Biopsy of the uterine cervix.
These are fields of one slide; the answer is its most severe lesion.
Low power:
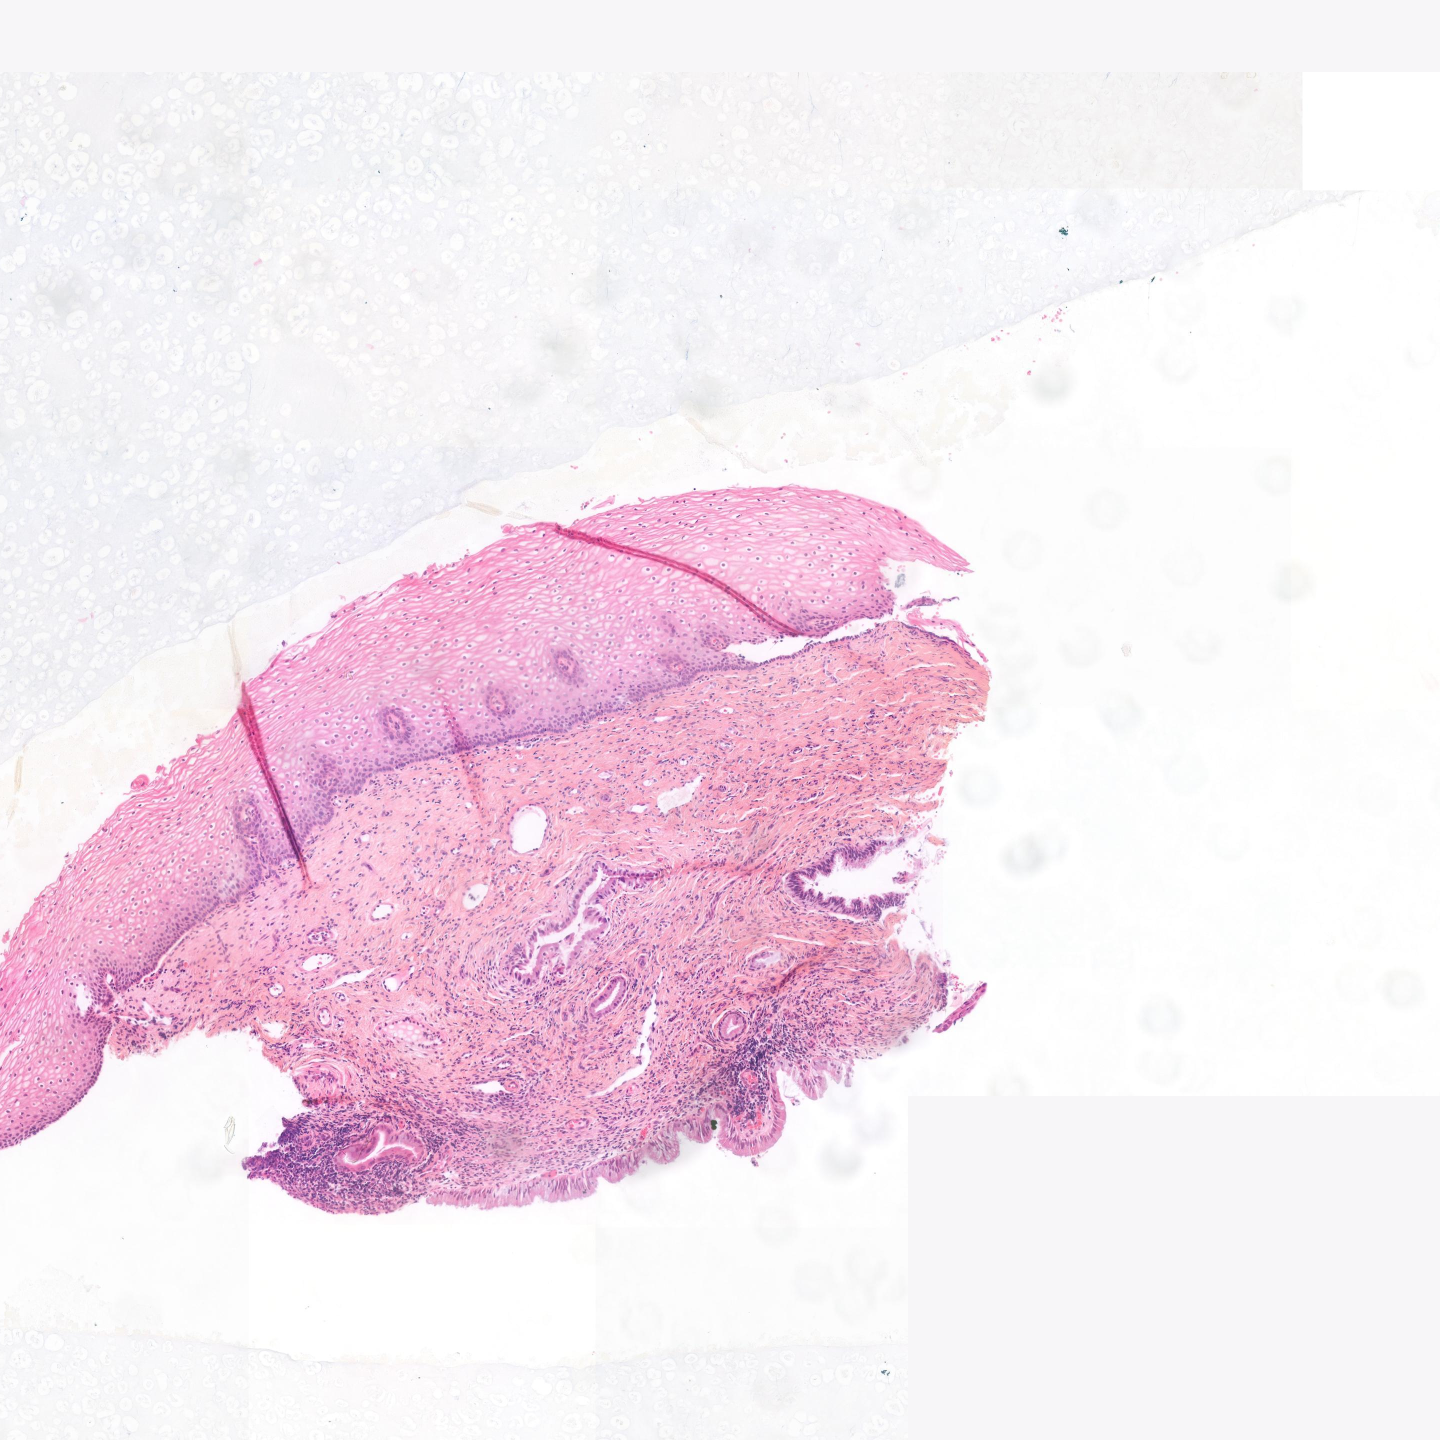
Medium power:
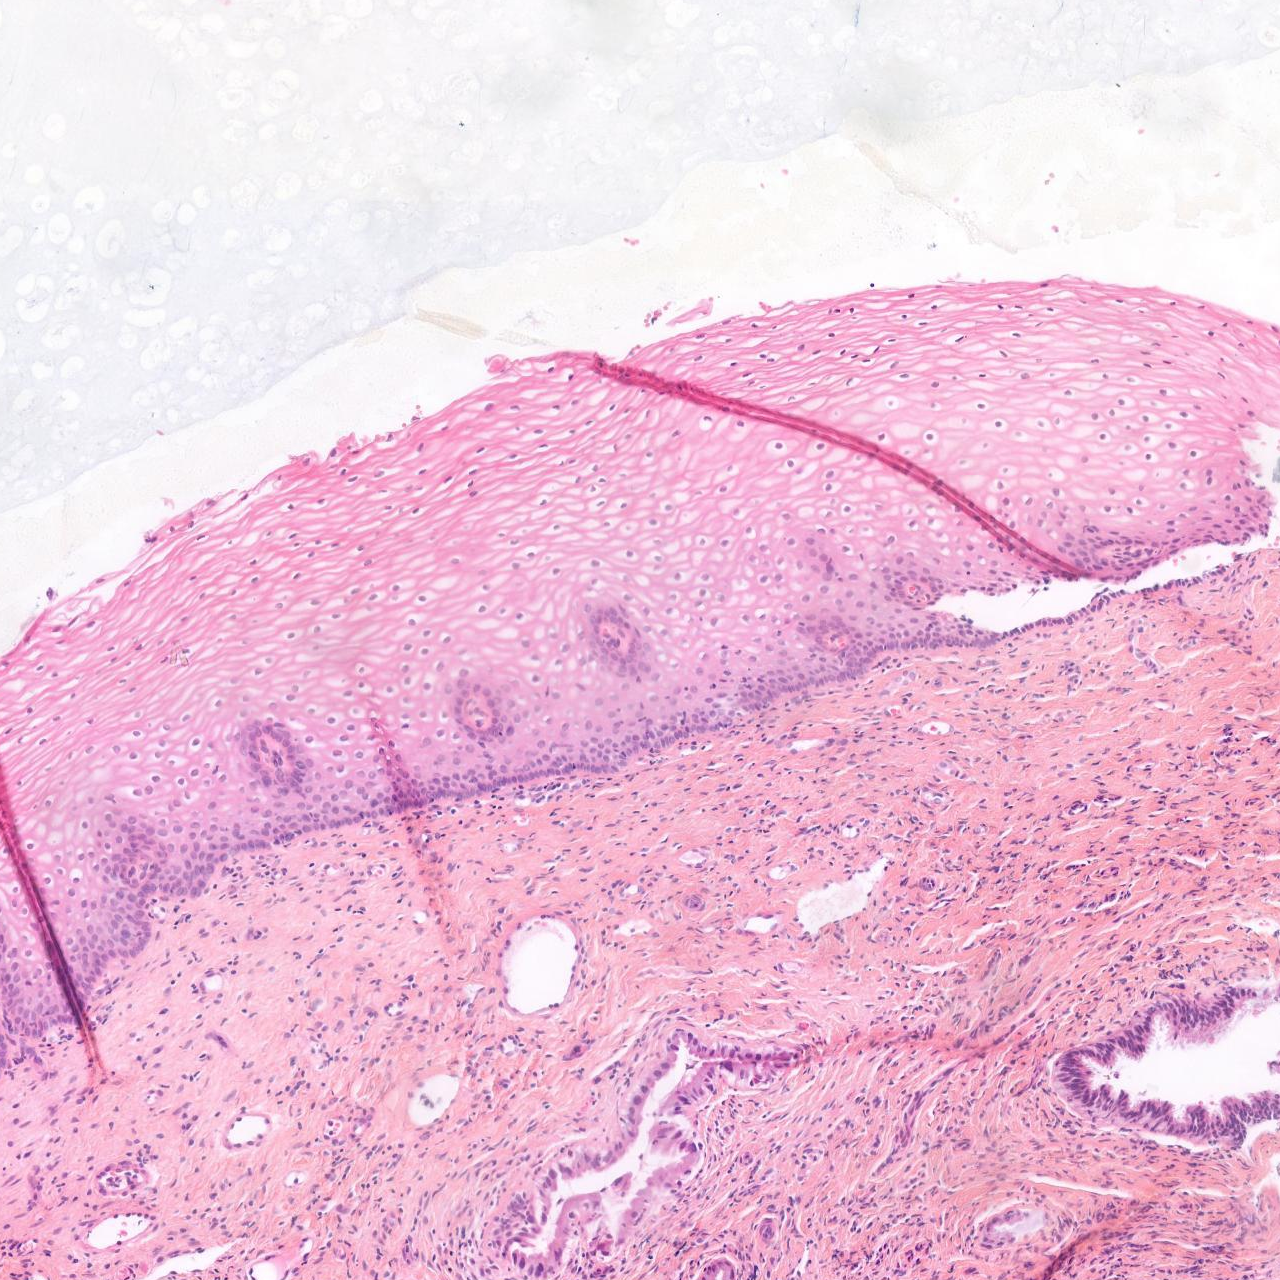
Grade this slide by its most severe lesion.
Slide grade: benign (normal or subnormal).